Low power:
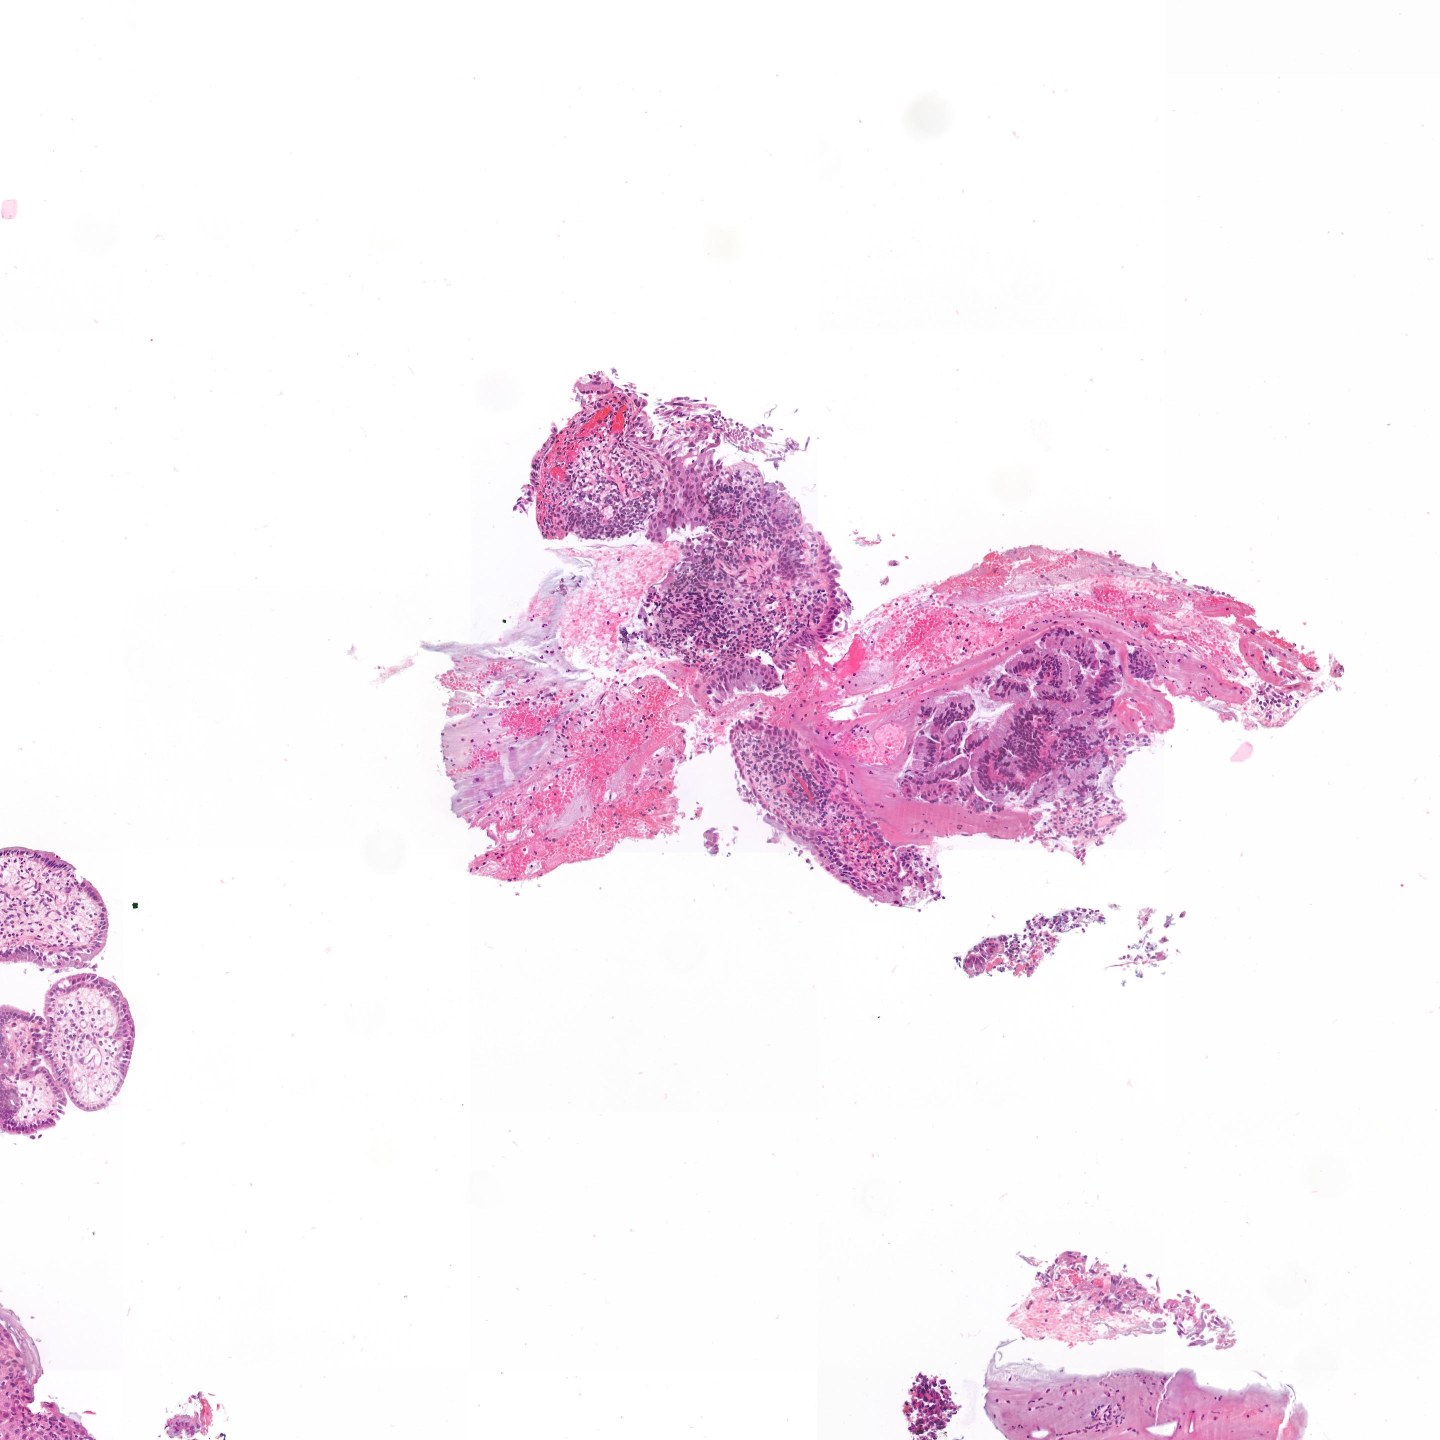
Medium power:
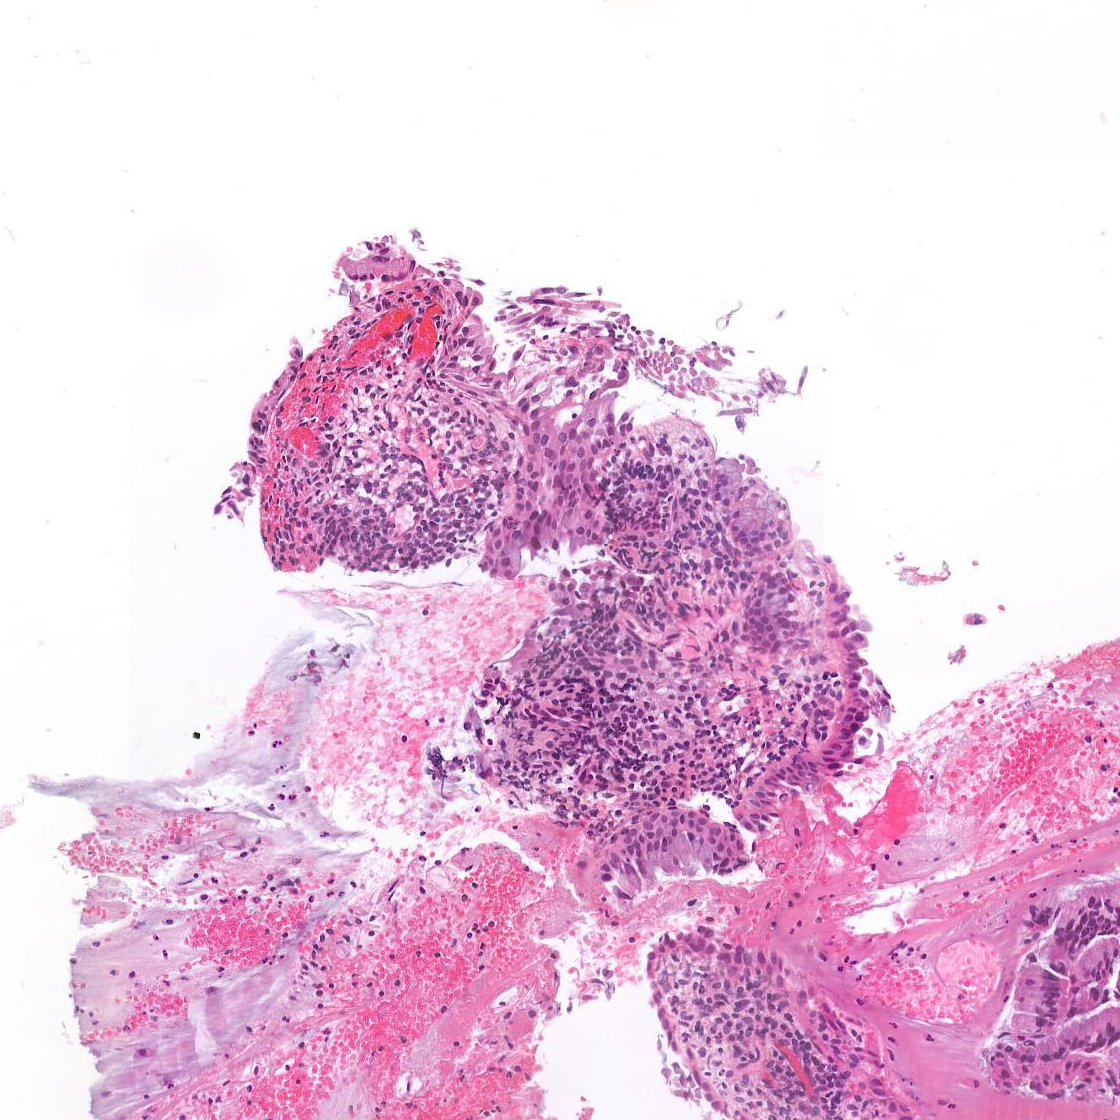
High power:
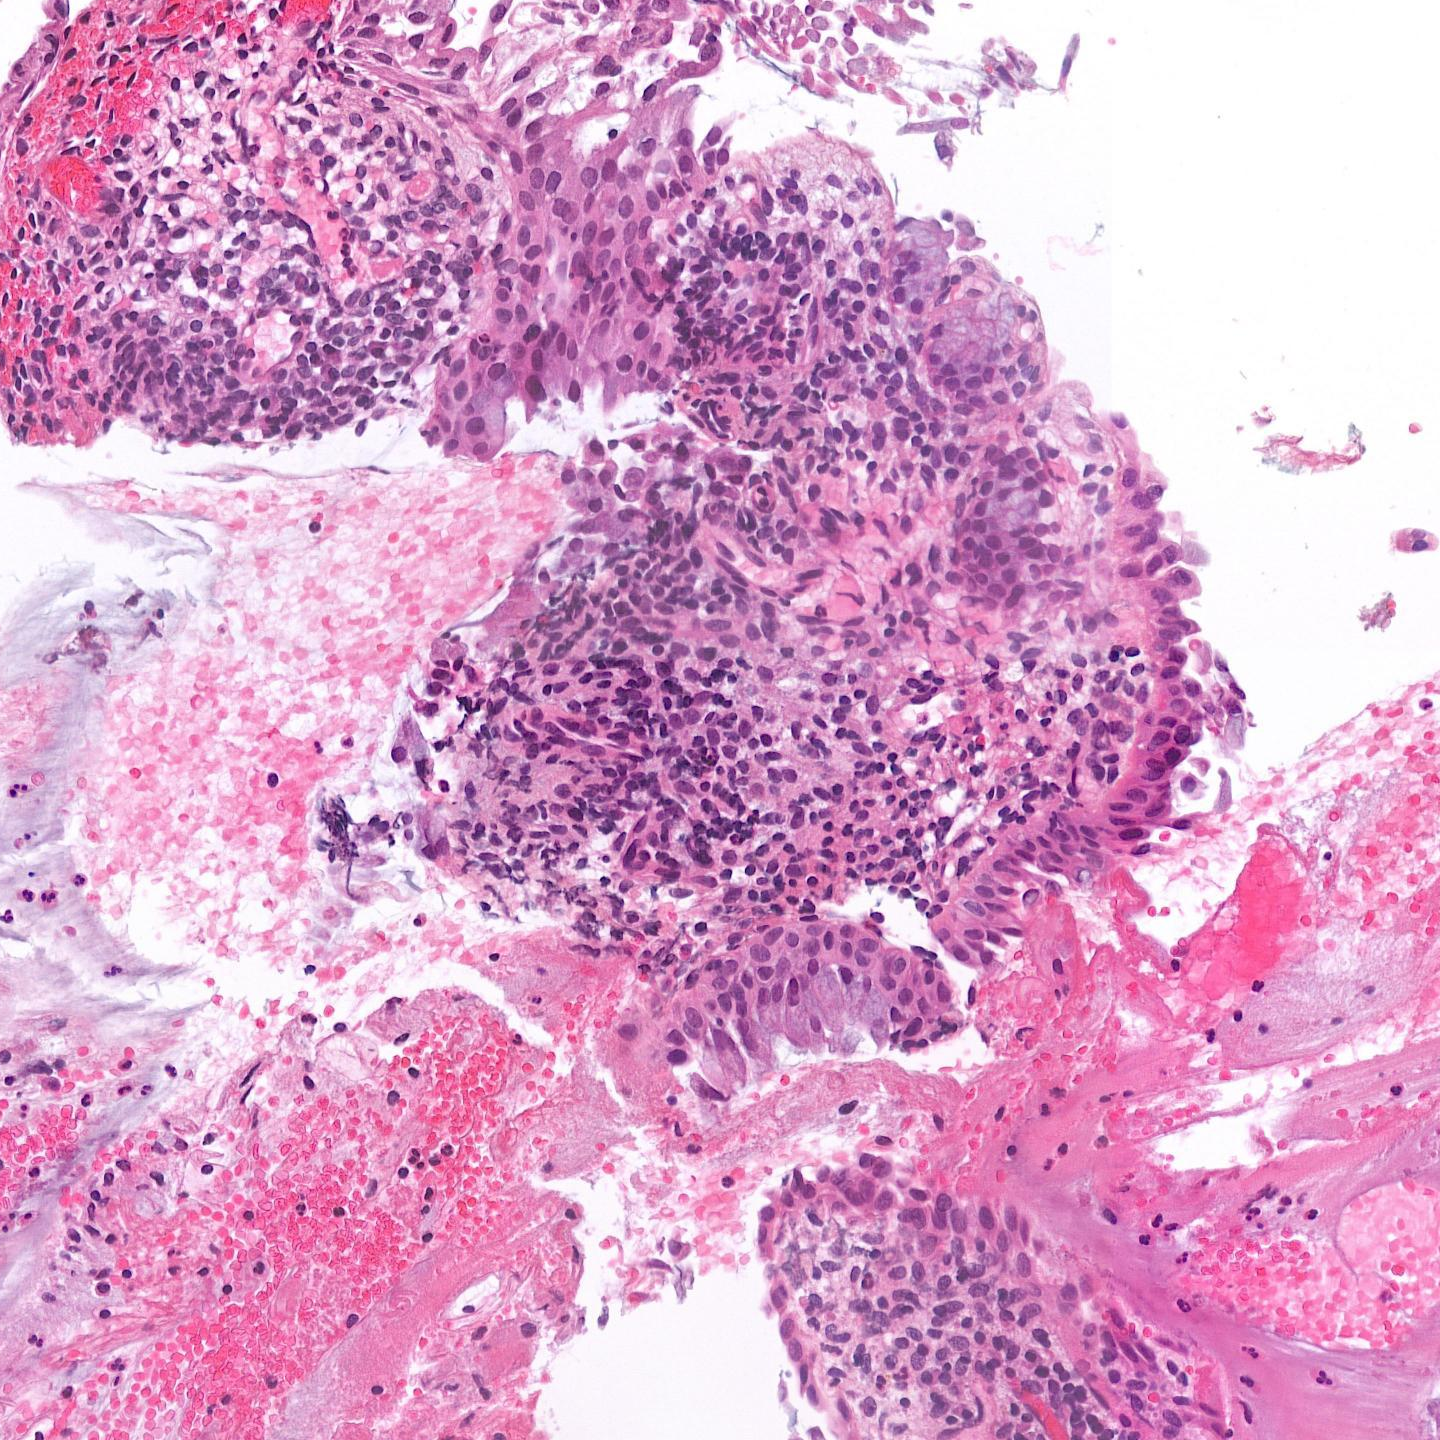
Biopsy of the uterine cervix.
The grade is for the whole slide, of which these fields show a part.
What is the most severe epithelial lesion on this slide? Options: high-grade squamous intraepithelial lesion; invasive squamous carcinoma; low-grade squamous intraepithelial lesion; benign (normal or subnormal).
Benign (normal or subnormal).